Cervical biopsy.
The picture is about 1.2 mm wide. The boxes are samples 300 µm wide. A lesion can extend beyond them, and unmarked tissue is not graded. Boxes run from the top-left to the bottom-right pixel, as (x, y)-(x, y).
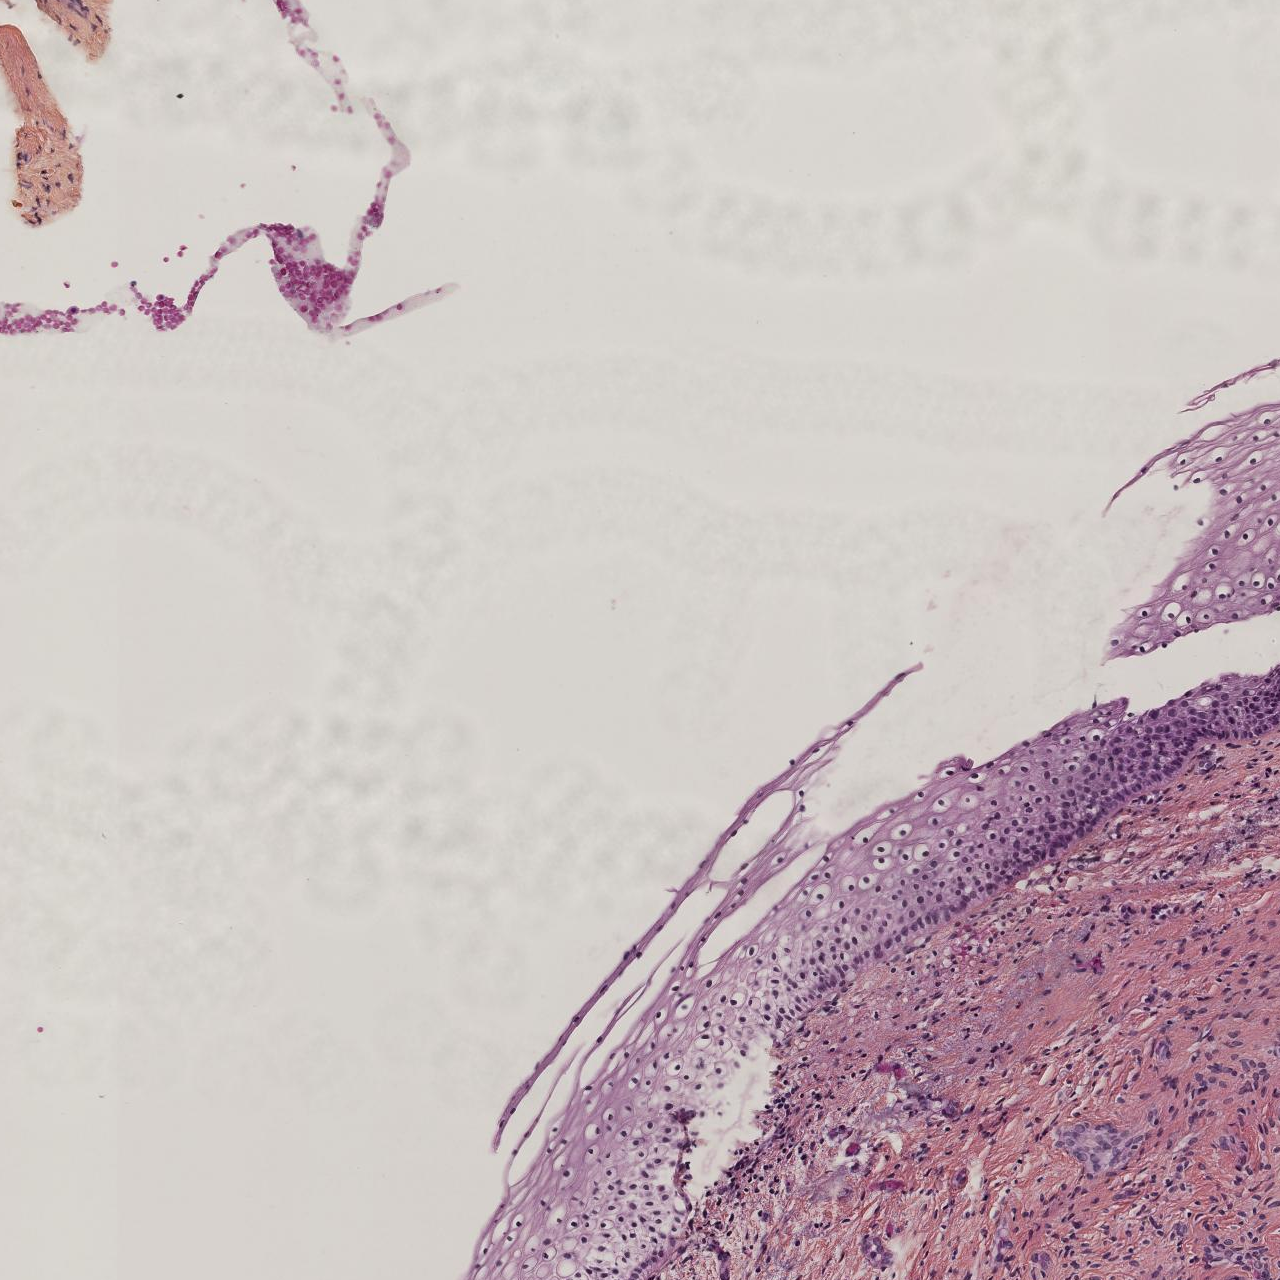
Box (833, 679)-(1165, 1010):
Benign.